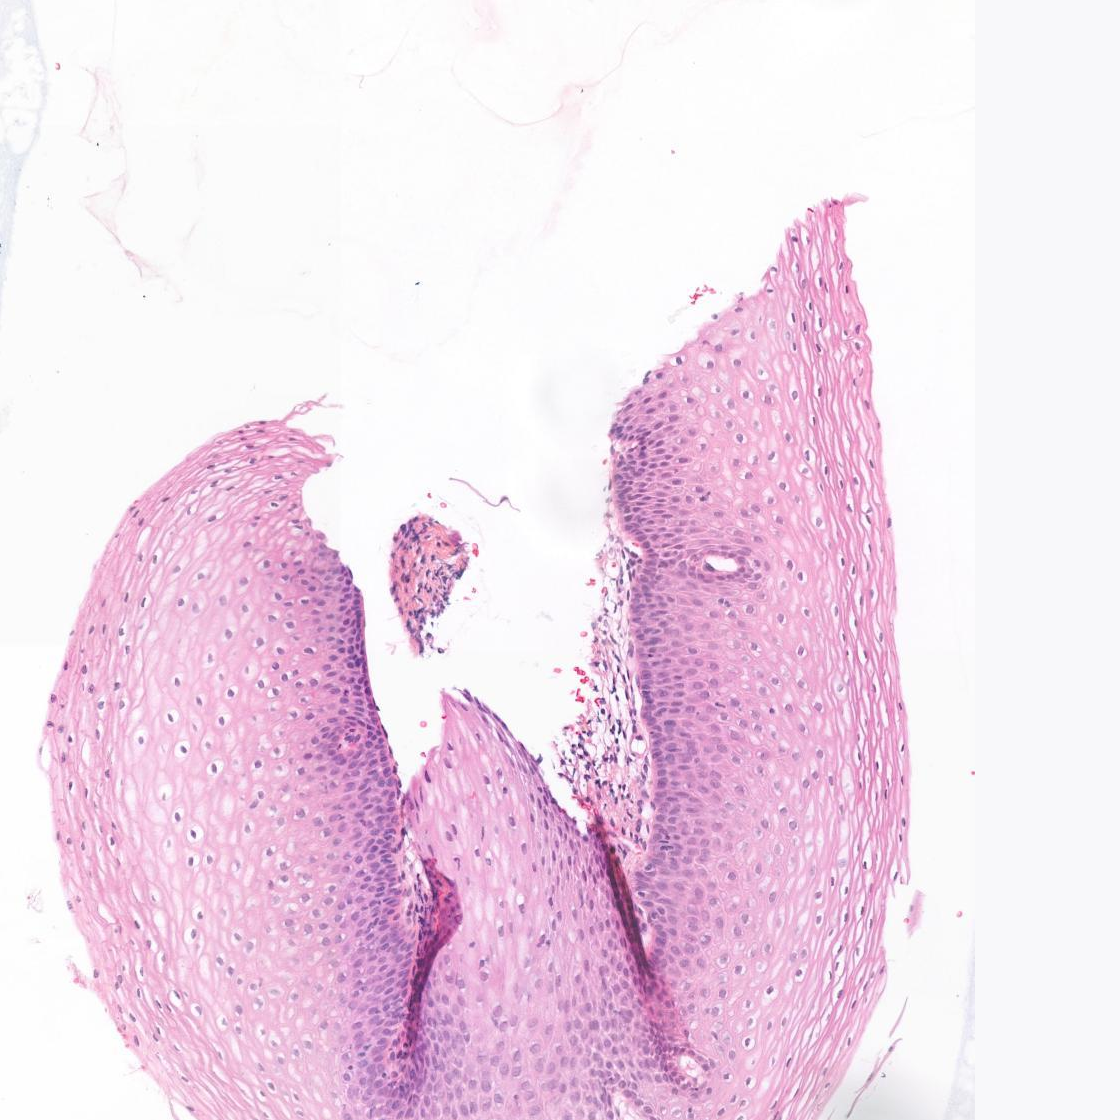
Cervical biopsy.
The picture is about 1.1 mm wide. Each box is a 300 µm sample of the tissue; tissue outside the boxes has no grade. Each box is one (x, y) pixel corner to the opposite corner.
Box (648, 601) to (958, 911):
Benign.
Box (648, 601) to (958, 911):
Benign.
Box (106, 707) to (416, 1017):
Benign.